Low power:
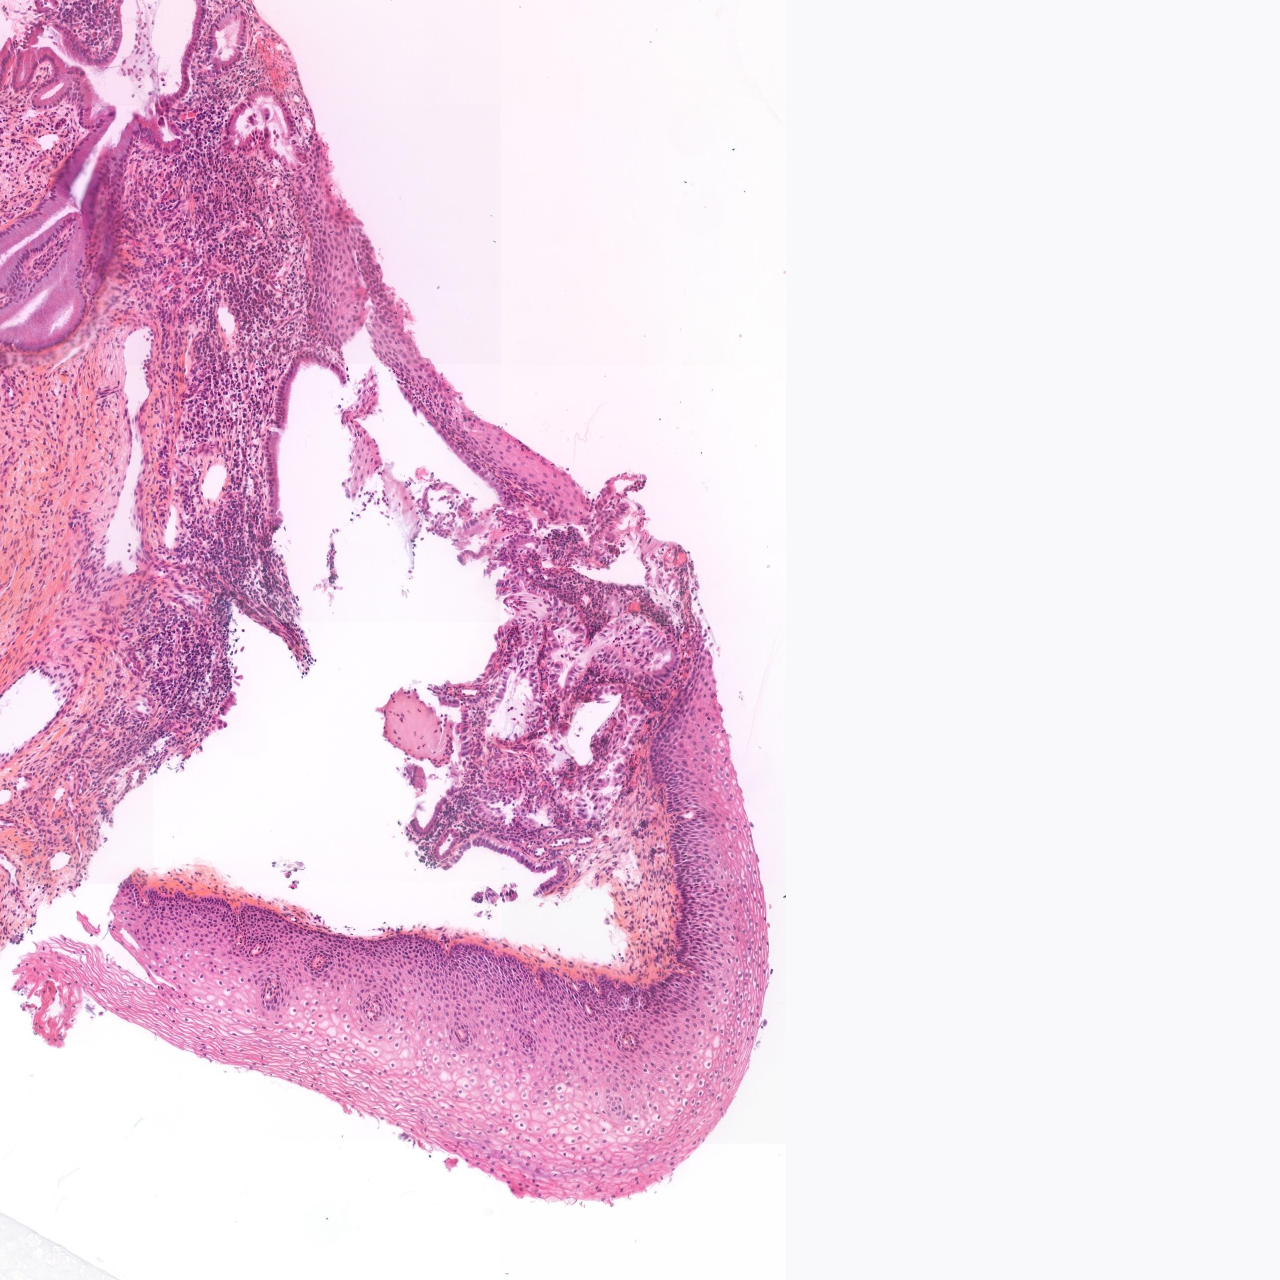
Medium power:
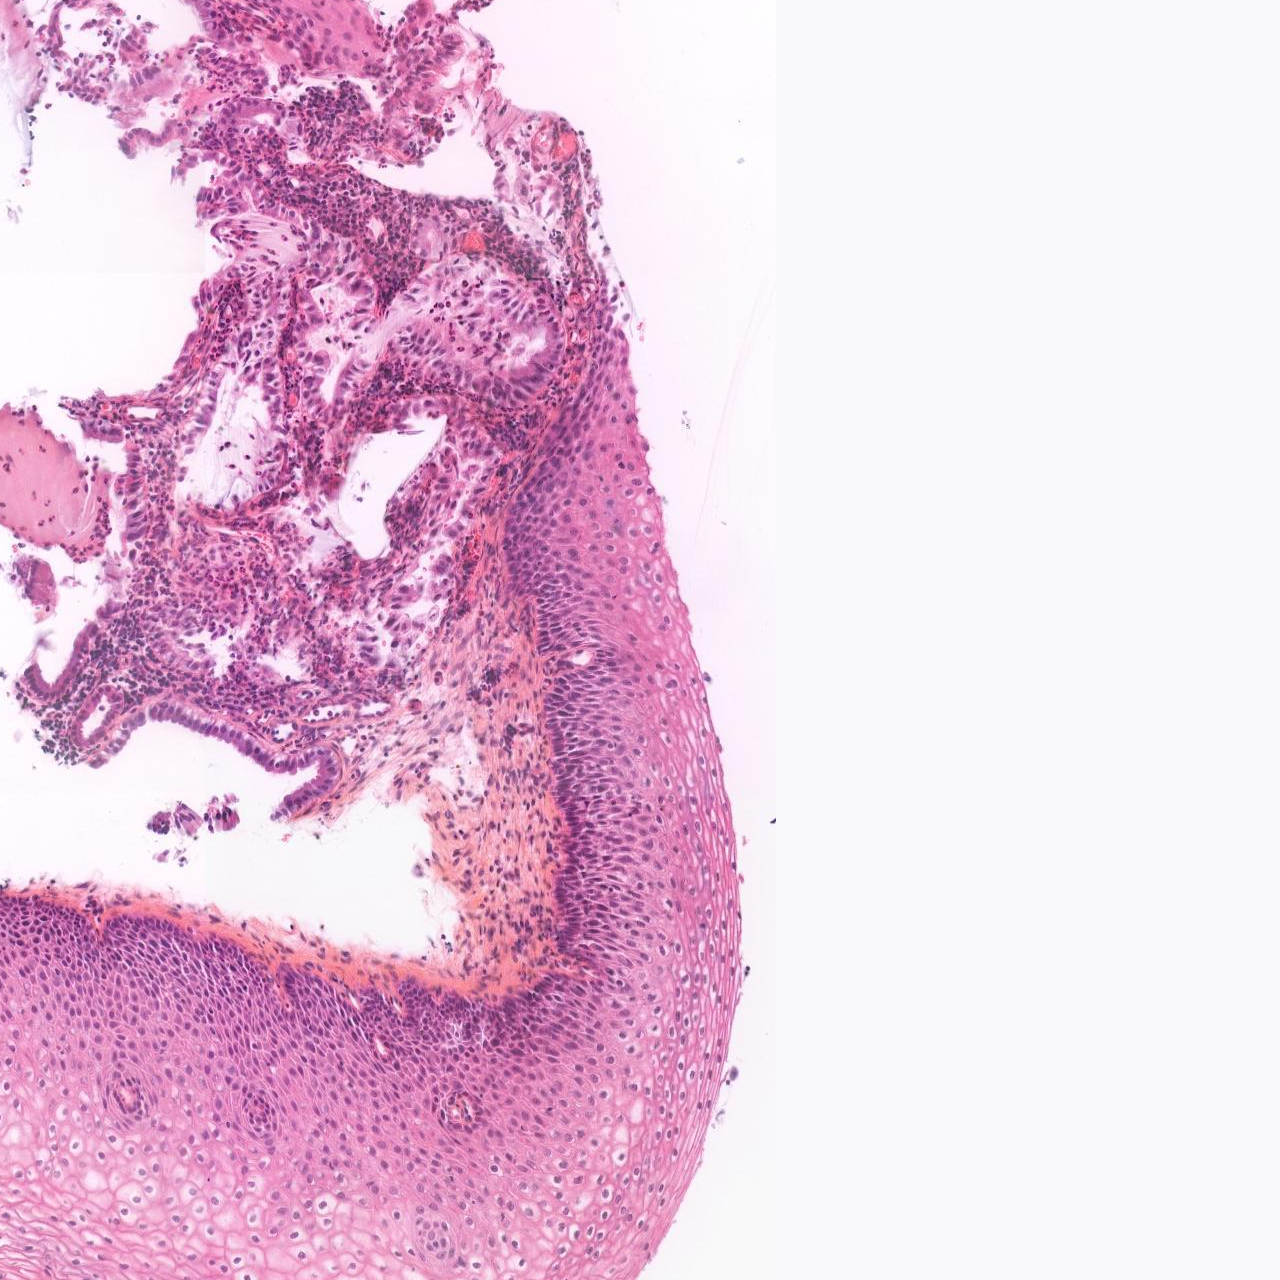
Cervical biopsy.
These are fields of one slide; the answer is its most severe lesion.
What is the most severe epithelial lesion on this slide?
Low-grade squamous intraepithelial lesion.